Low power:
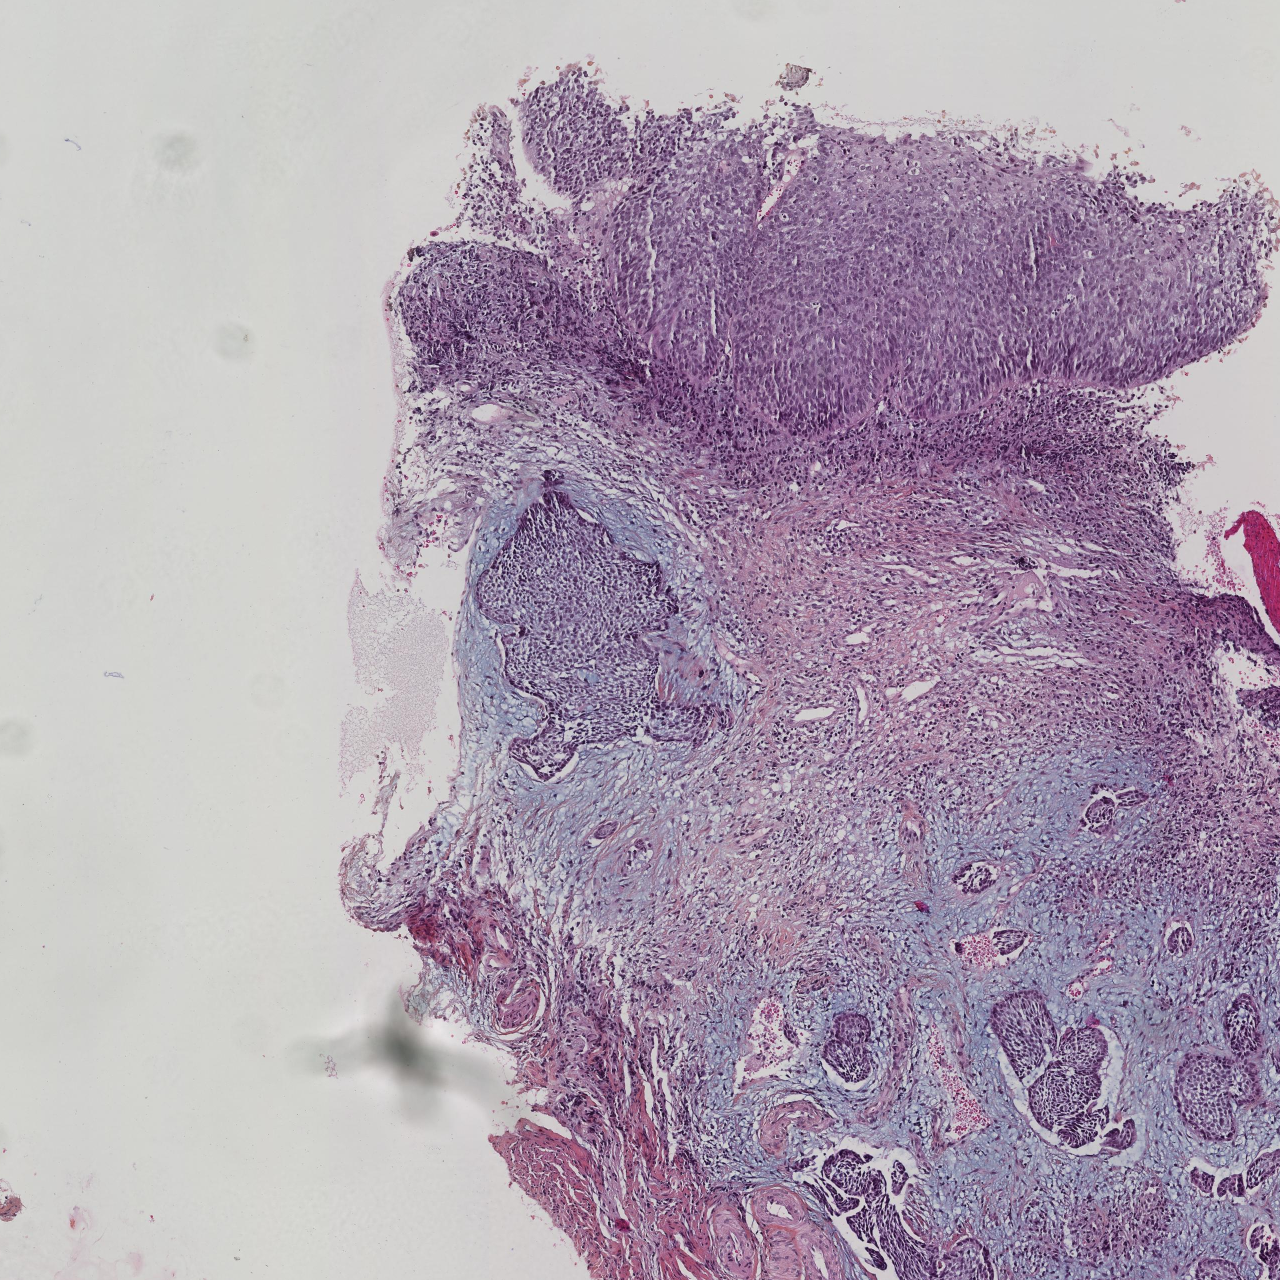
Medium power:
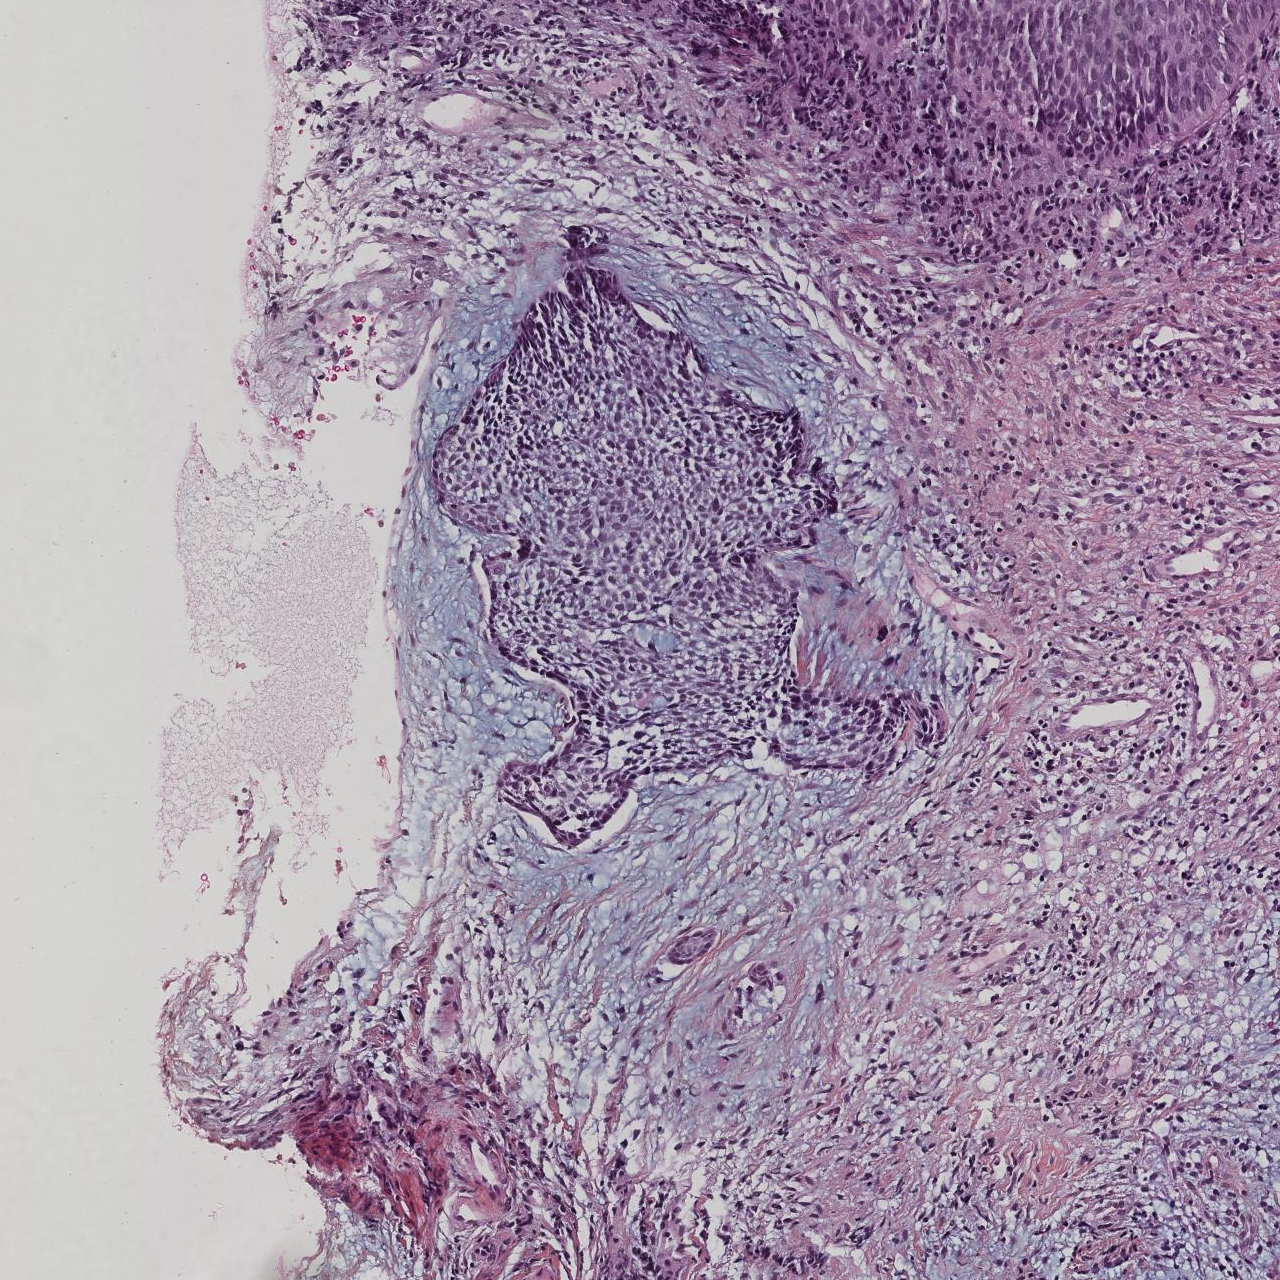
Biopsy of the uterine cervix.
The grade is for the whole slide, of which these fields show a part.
Slide grade: invasive cancer (squamous carcinoma).